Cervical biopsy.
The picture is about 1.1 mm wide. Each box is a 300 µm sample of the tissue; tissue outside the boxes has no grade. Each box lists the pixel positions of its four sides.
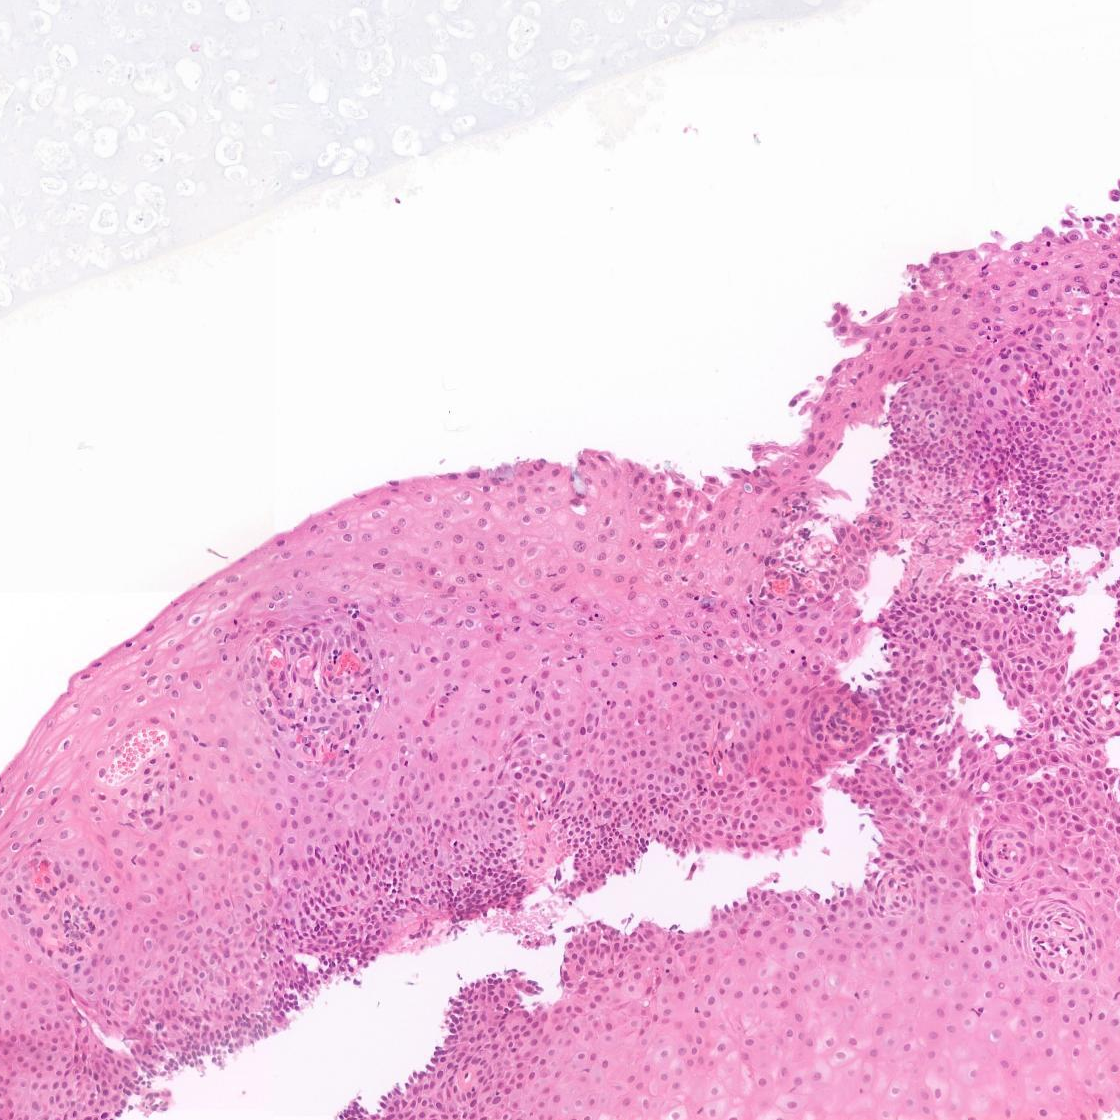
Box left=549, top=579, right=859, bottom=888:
Benign.
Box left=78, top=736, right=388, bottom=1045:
Benign.